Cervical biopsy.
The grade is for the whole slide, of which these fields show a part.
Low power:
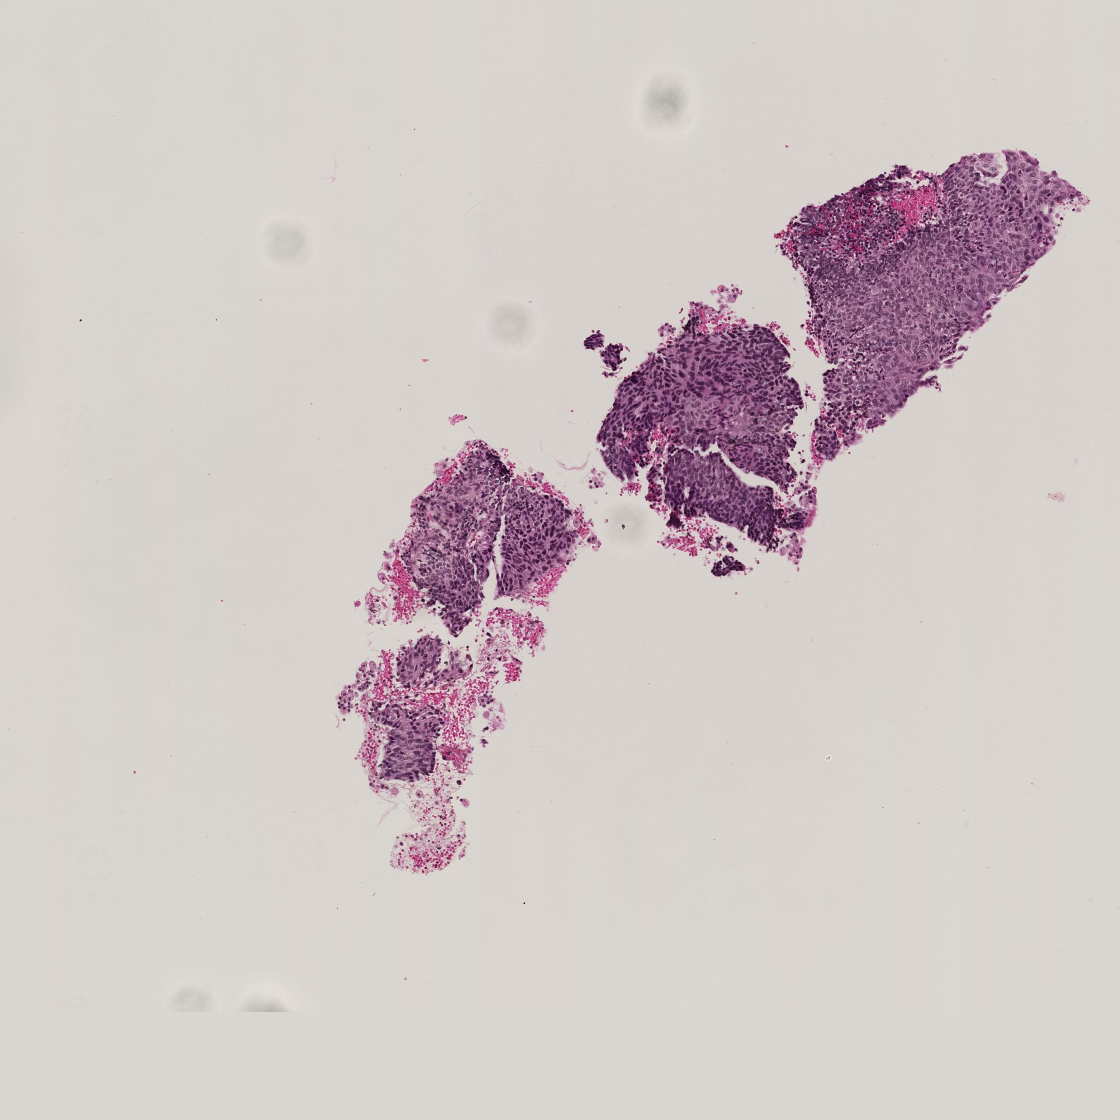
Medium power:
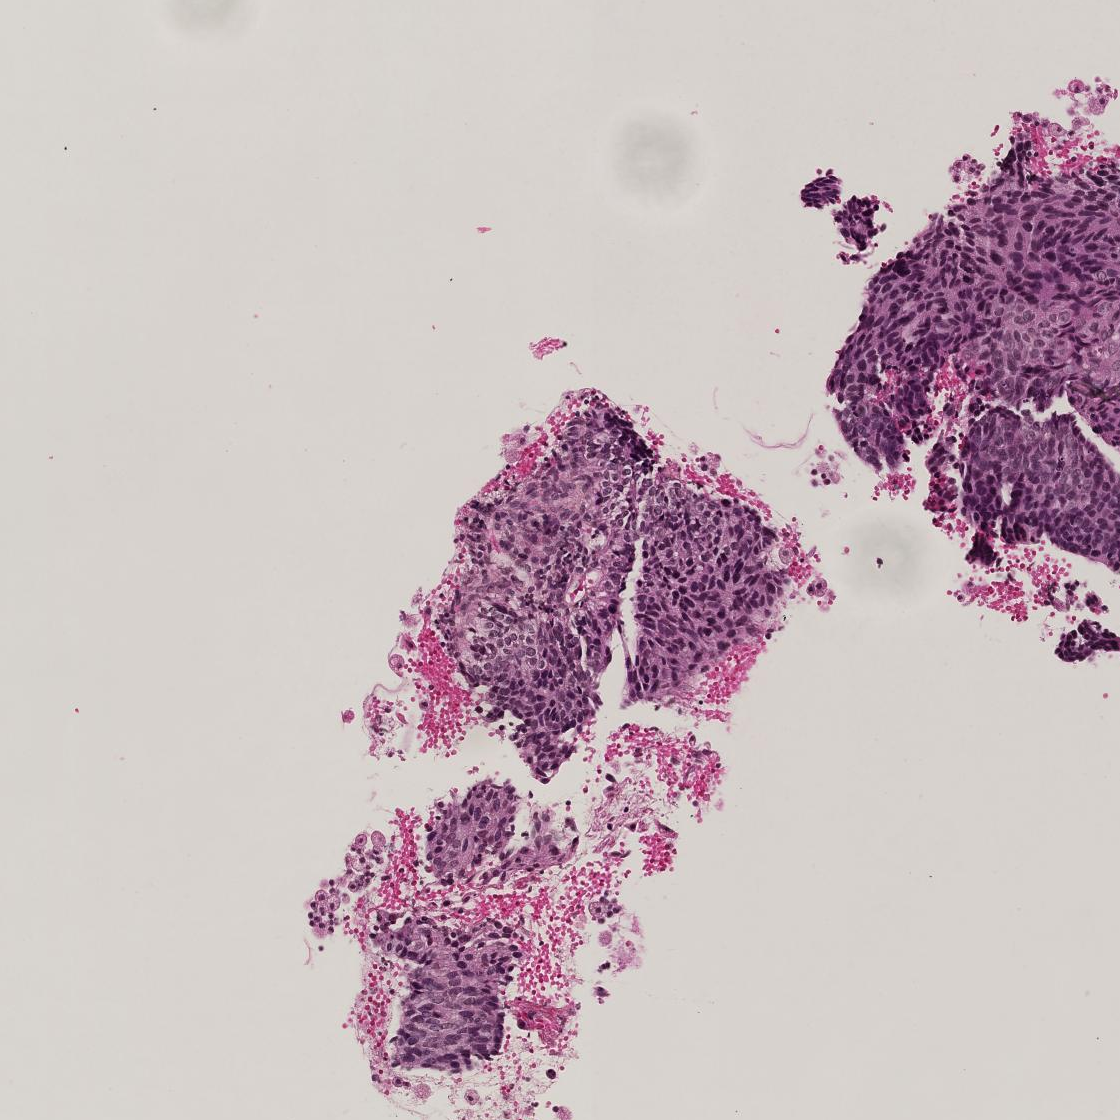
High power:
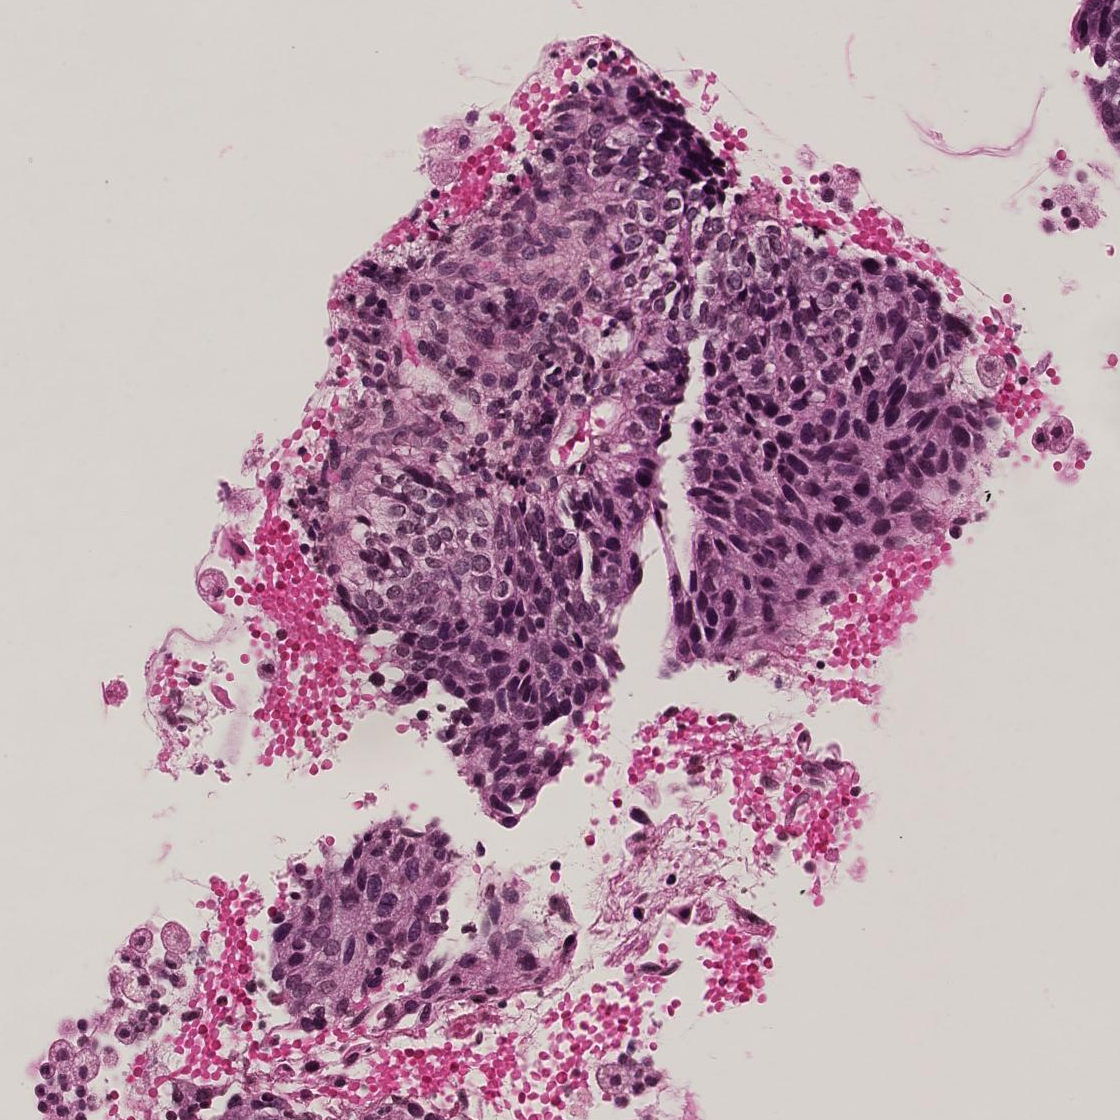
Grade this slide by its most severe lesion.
Slide grade: high-grade squamous intraepithelial lesion.